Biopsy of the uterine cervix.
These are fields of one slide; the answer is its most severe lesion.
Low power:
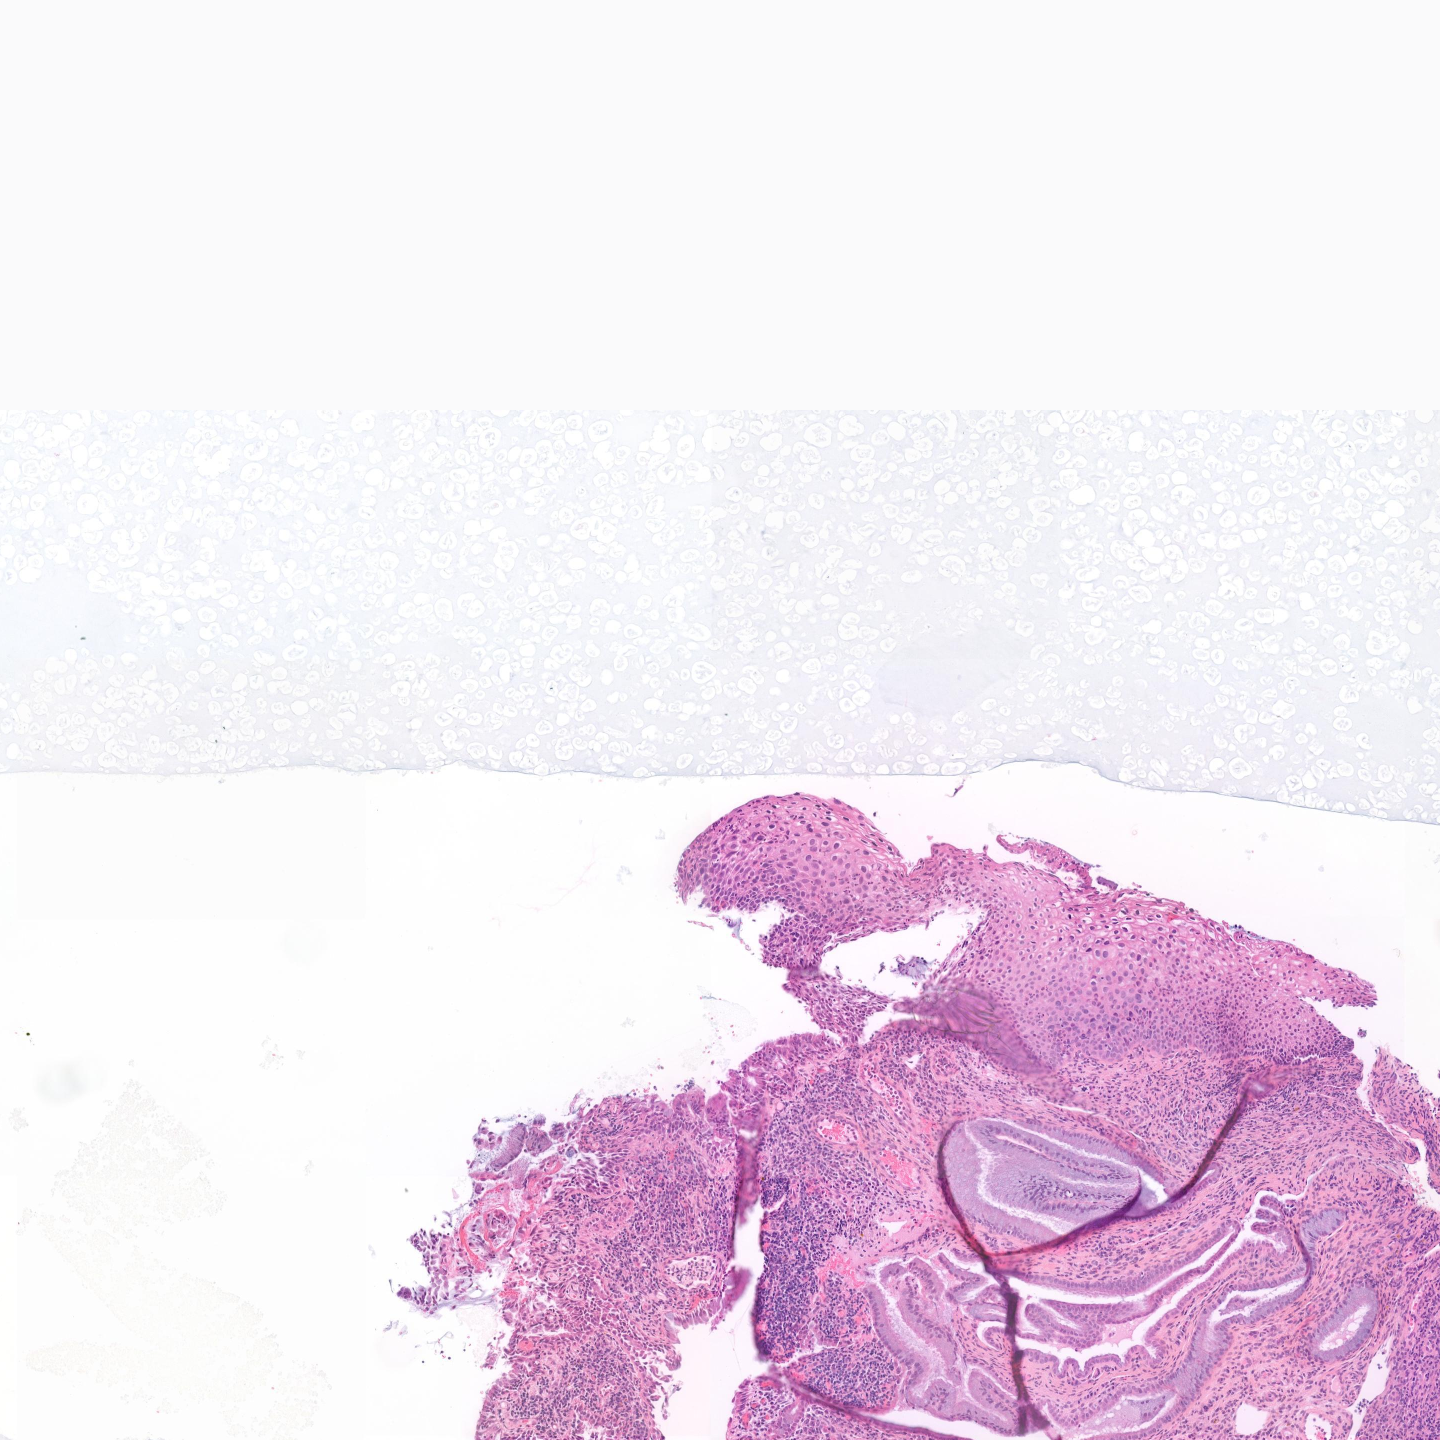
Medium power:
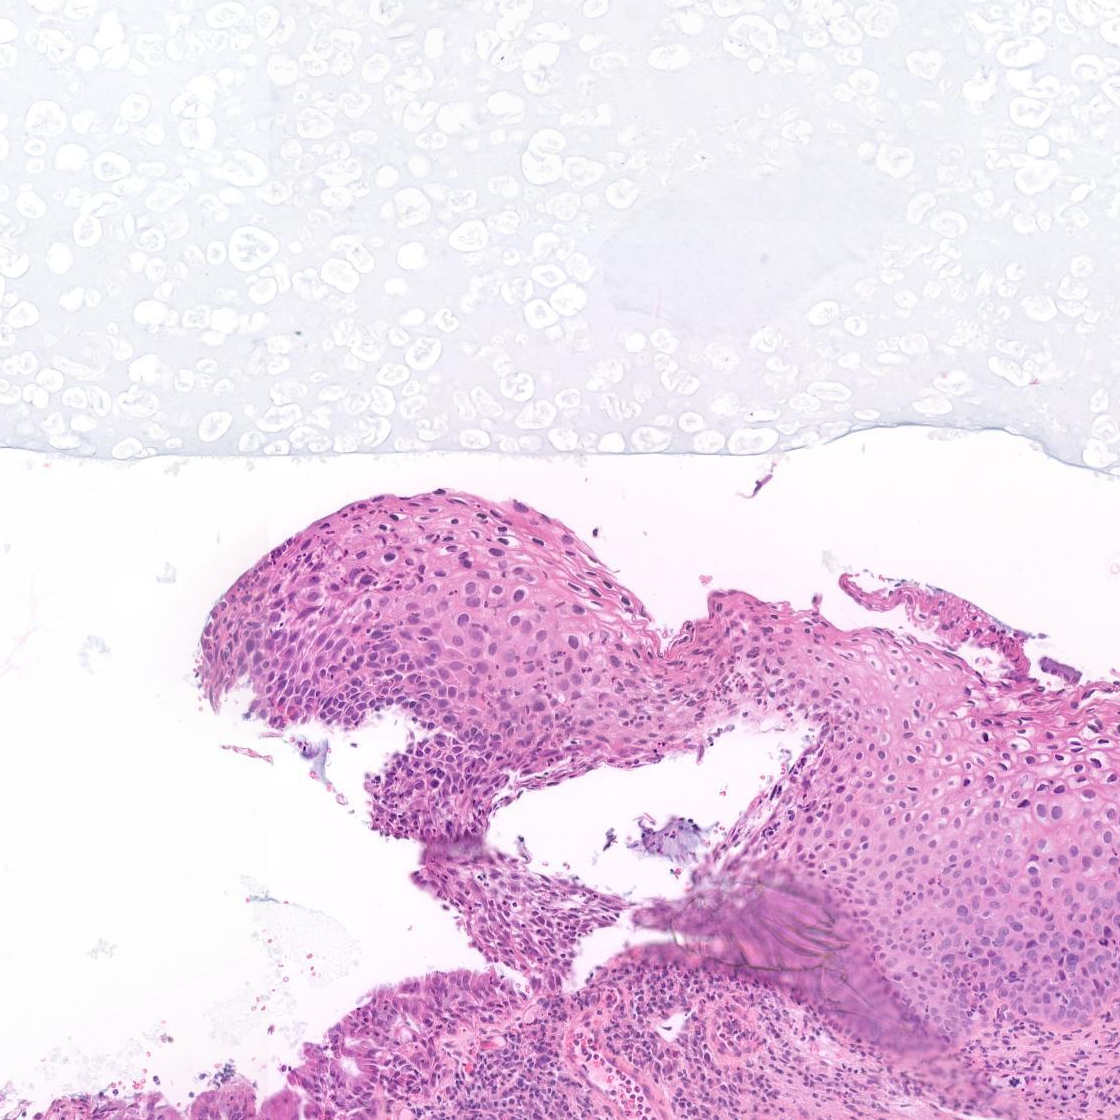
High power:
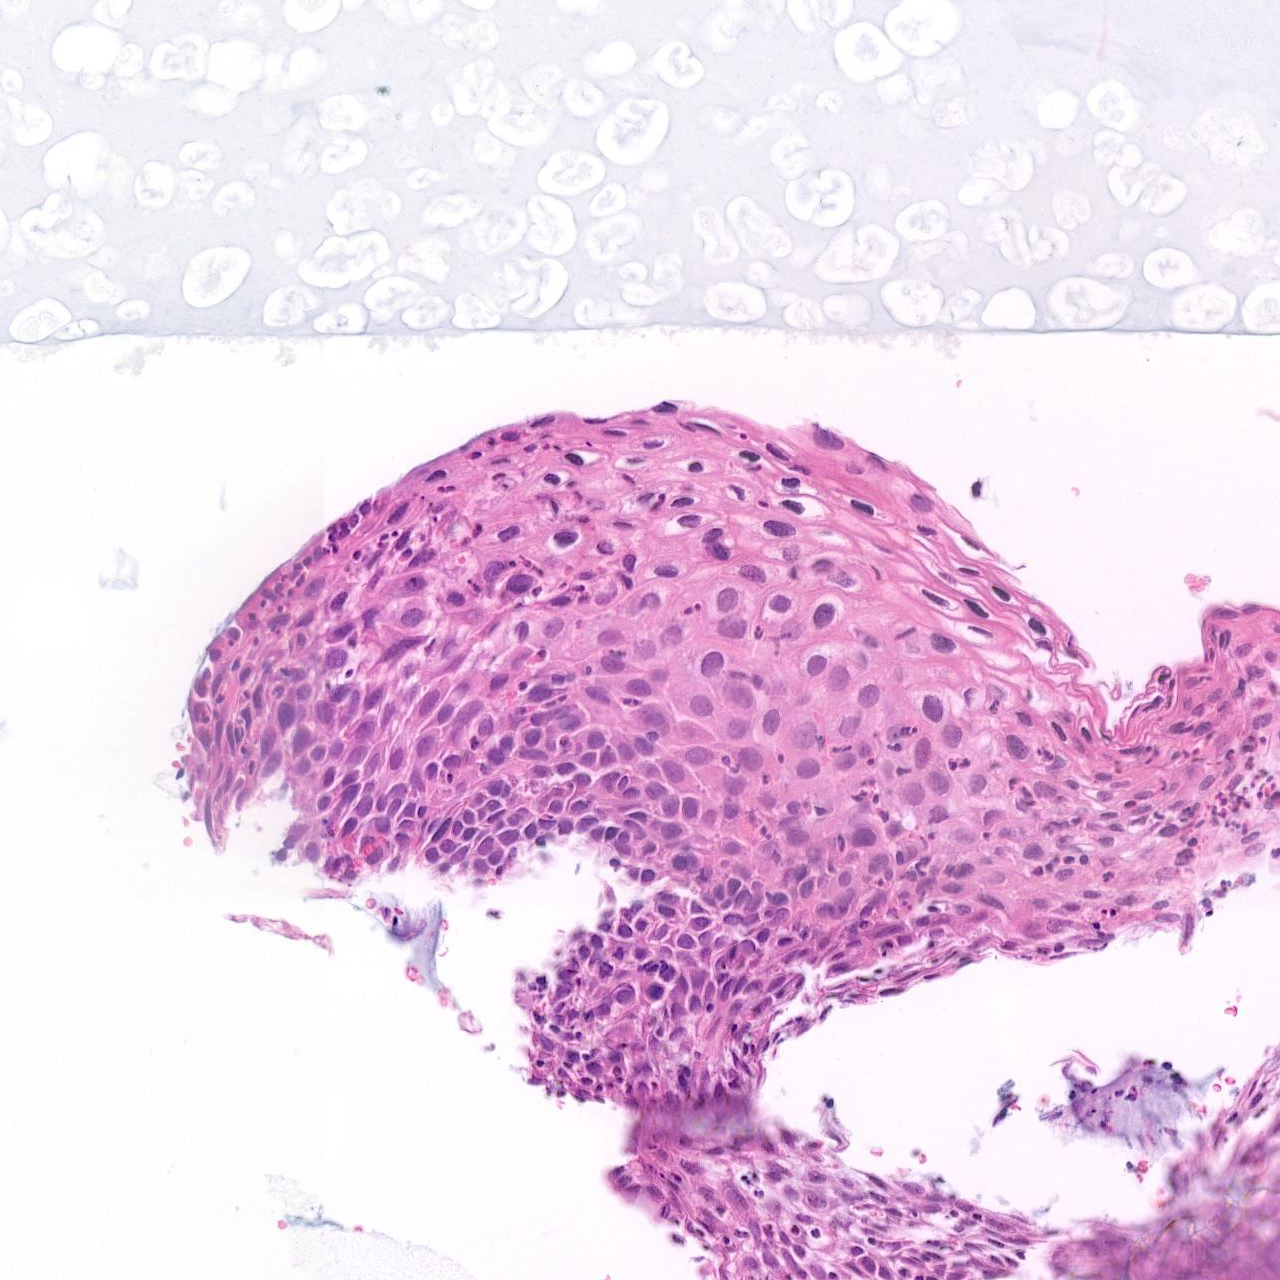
Most severe finding on the slide: LSIL (low-grade squamous intraepithelial lesion).